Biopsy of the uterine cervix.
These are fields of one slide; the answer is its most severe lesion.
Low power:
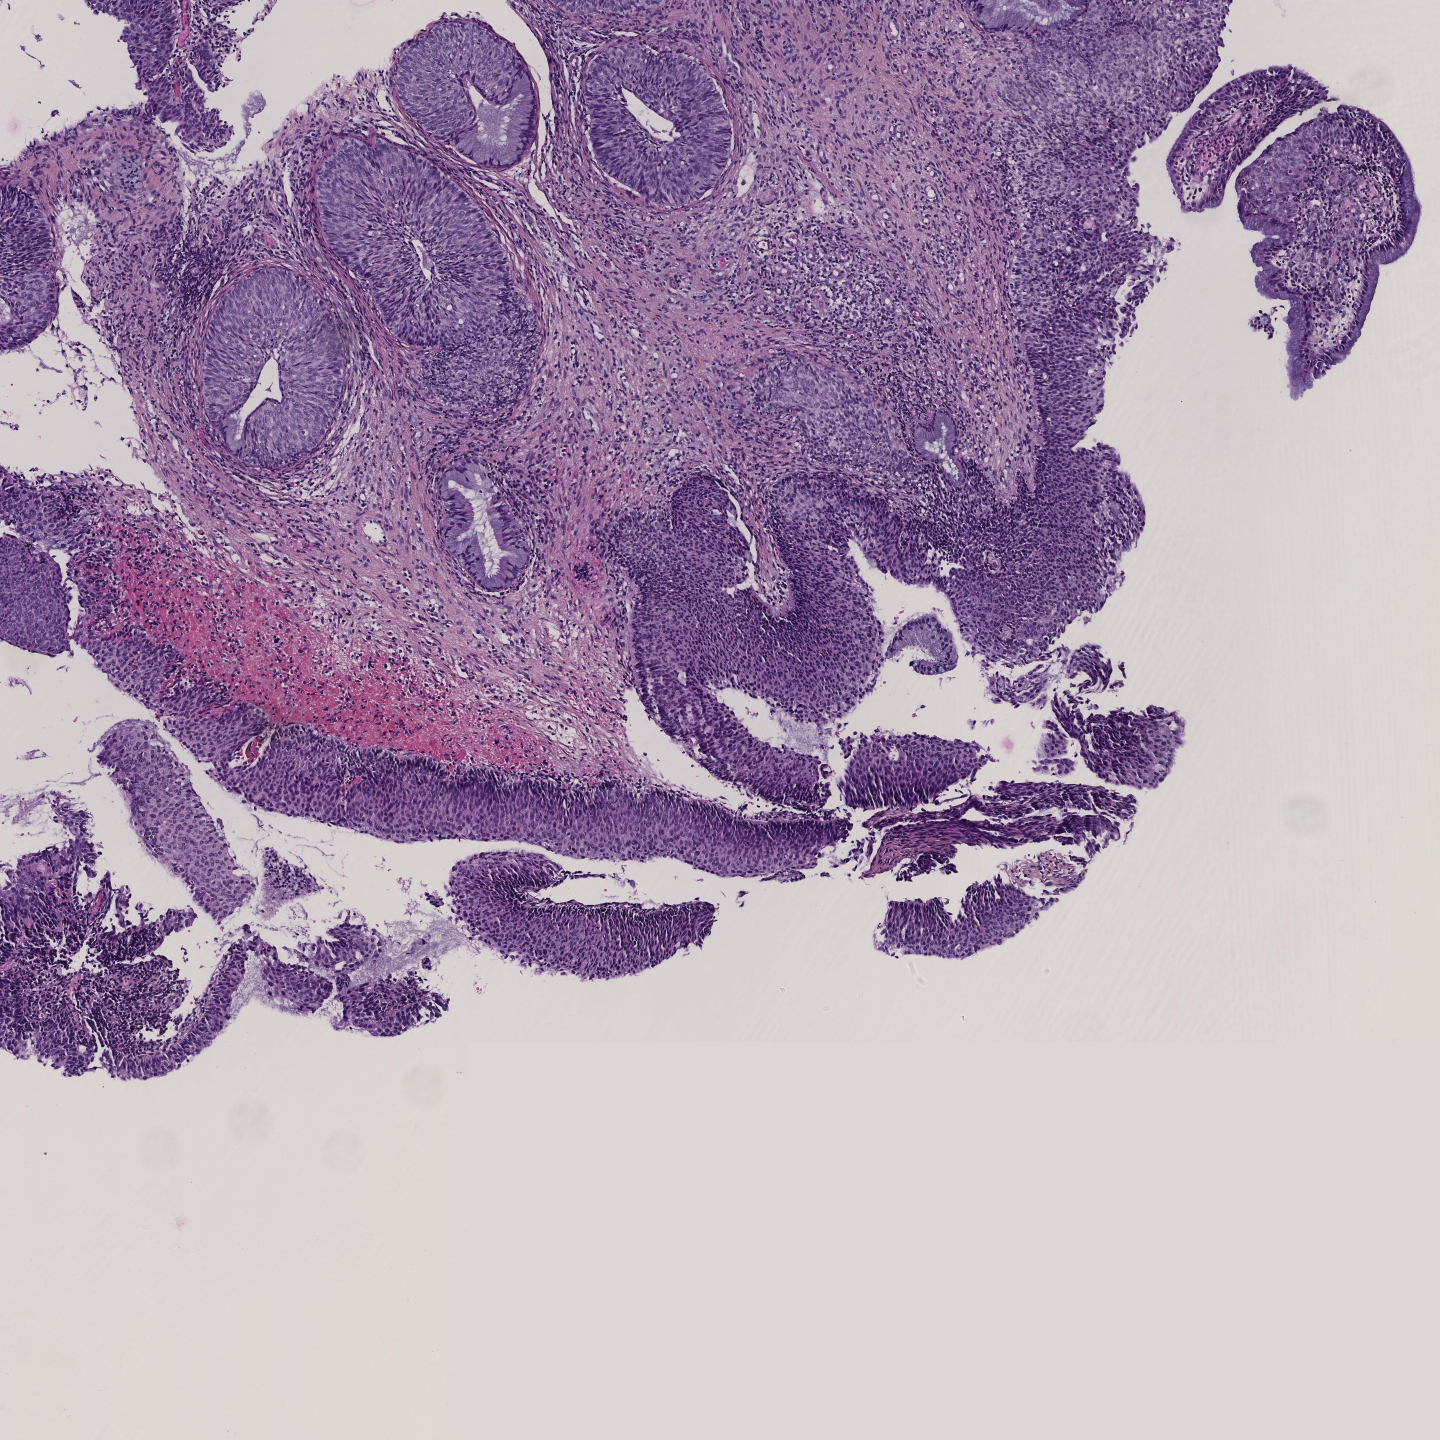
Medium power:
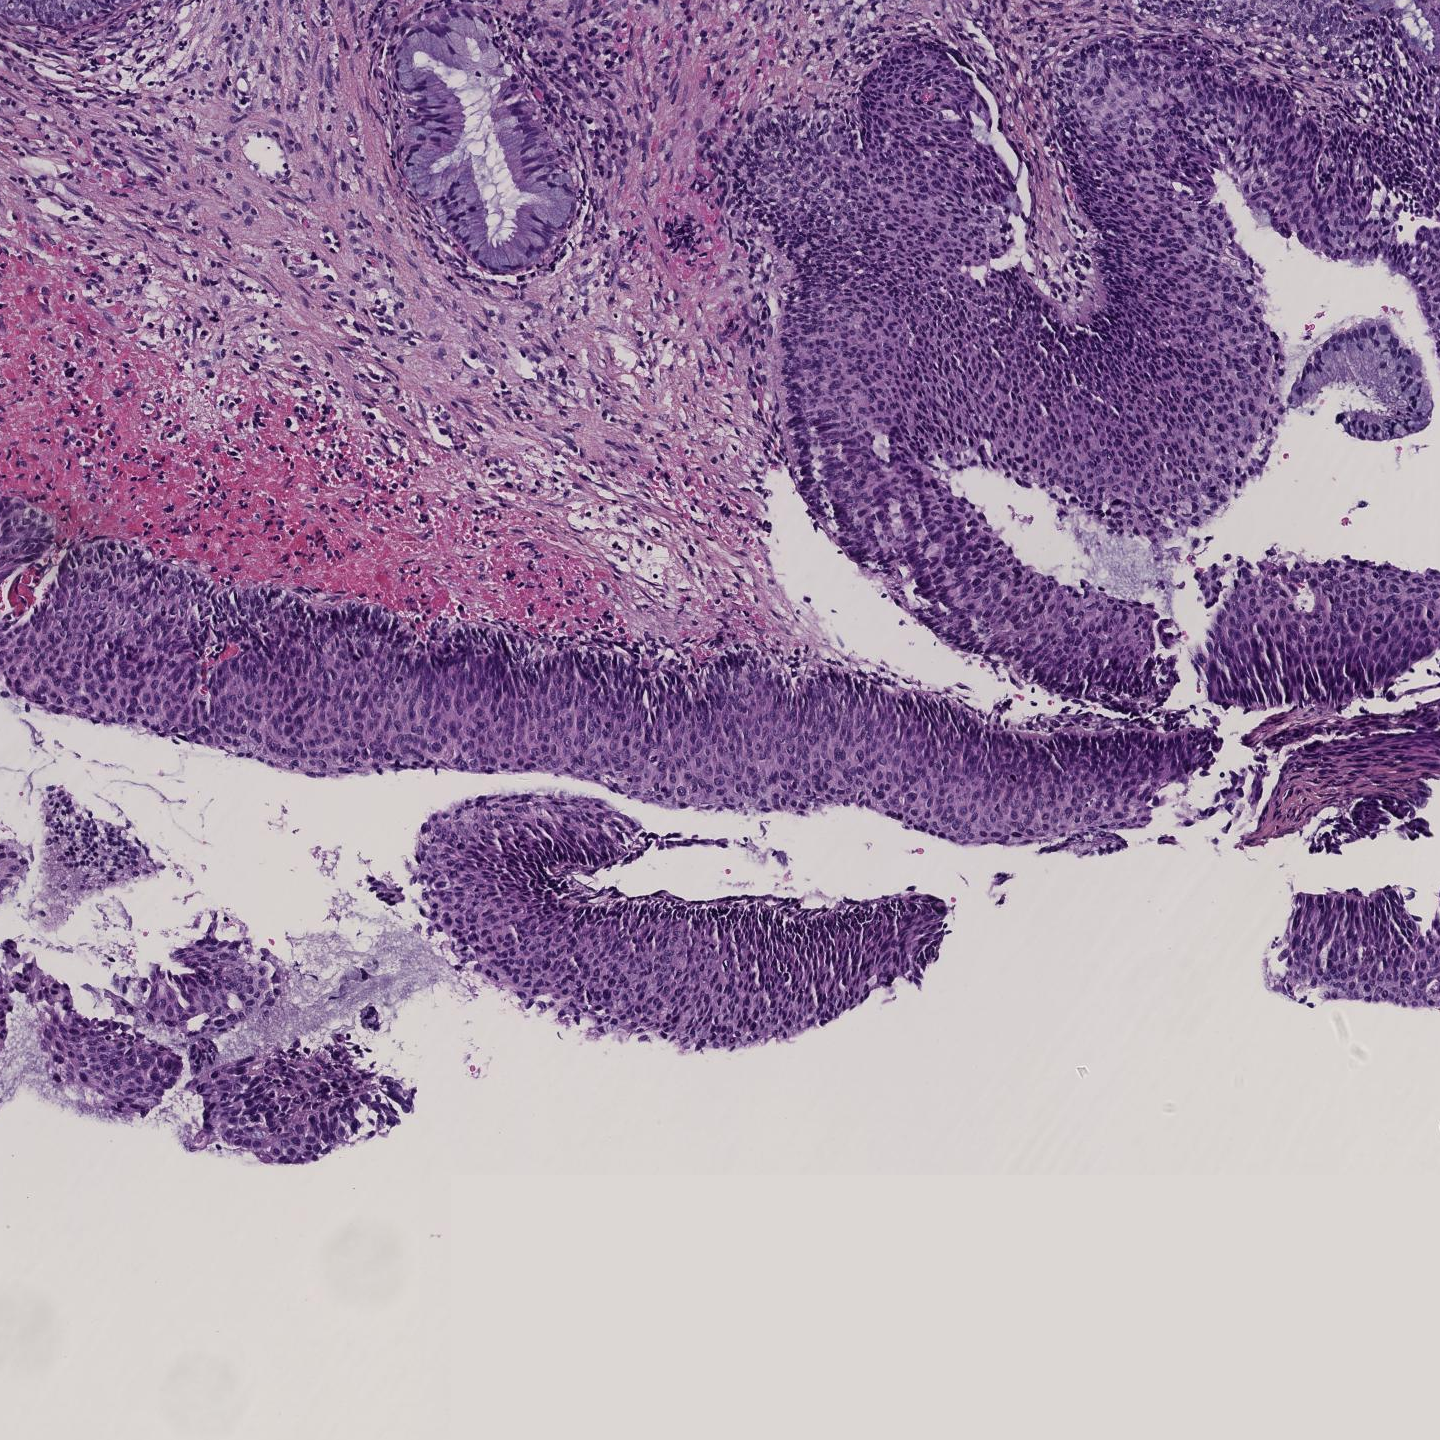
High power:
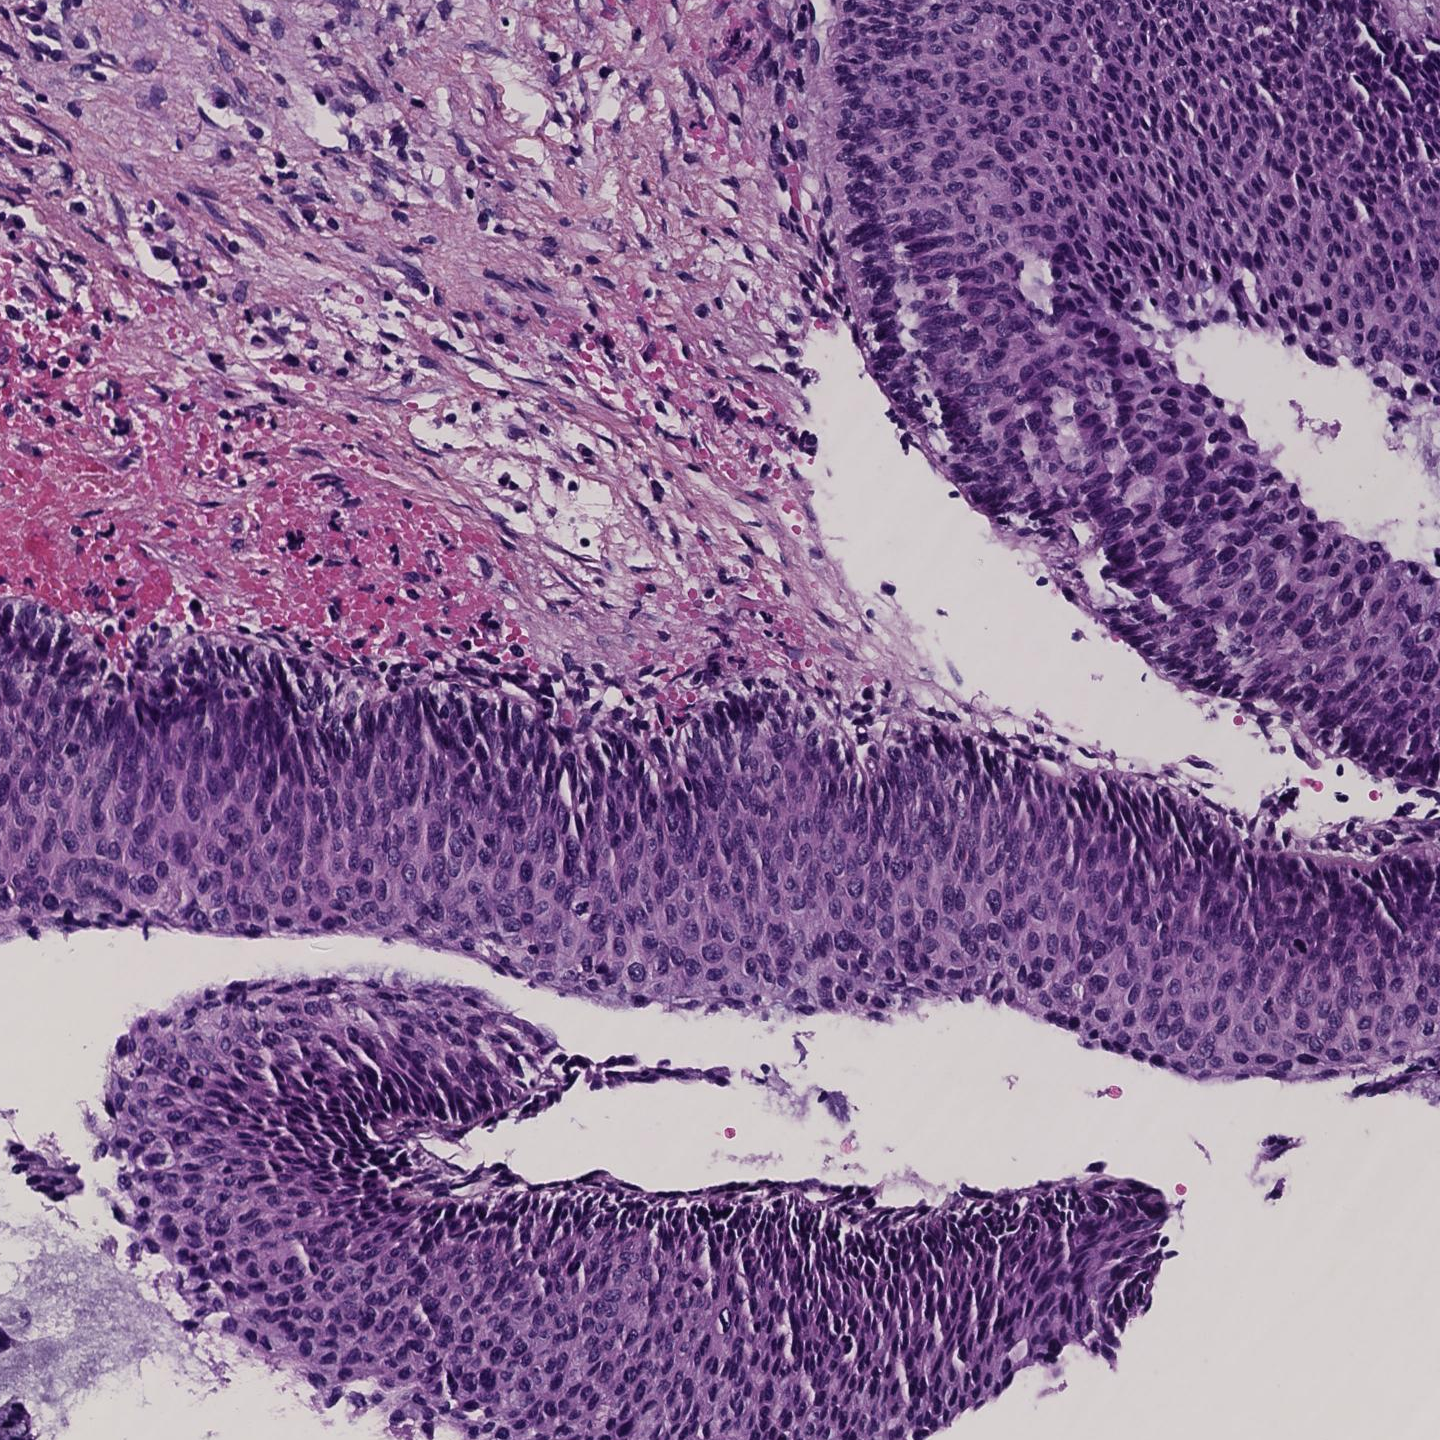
Most severe finding on the slide: high-grade squamous intraepithelial lesion.